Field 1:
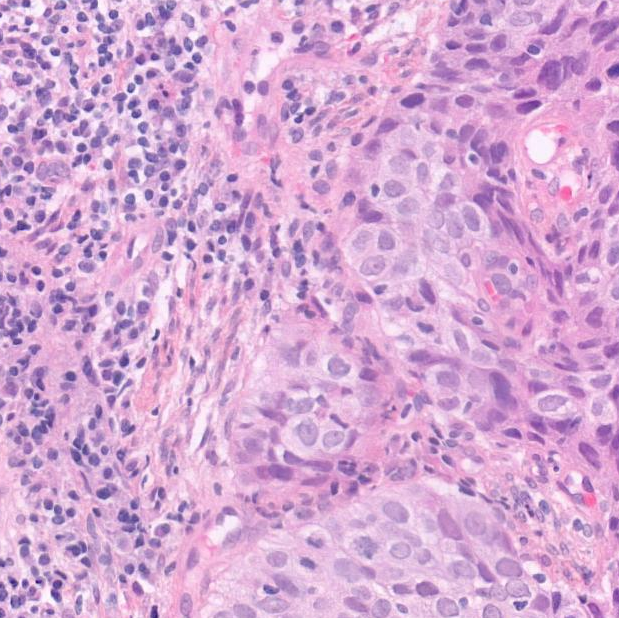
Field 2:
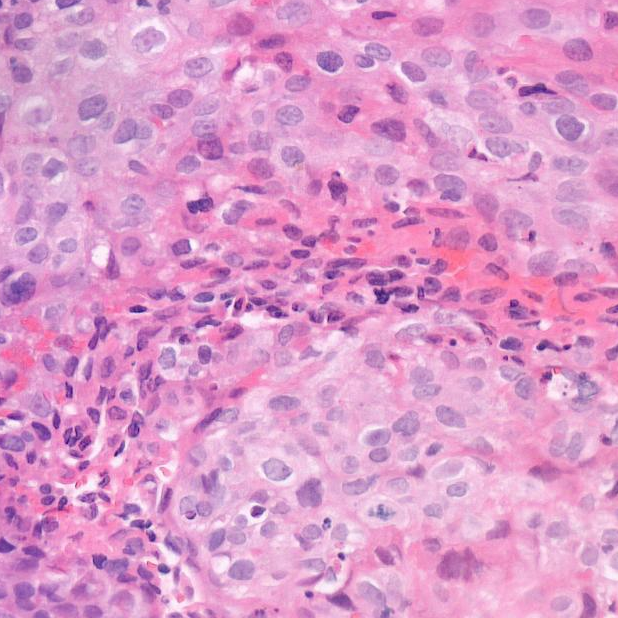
Biopsy of the uterine cervix.
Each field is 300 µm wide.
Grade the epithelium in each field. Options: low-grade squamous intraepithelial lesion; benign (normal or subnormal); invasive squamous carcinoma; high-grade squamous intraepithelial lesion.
Field 1: invasive squamous carcinoma.
Field 2: invasive squamous carcinoma.